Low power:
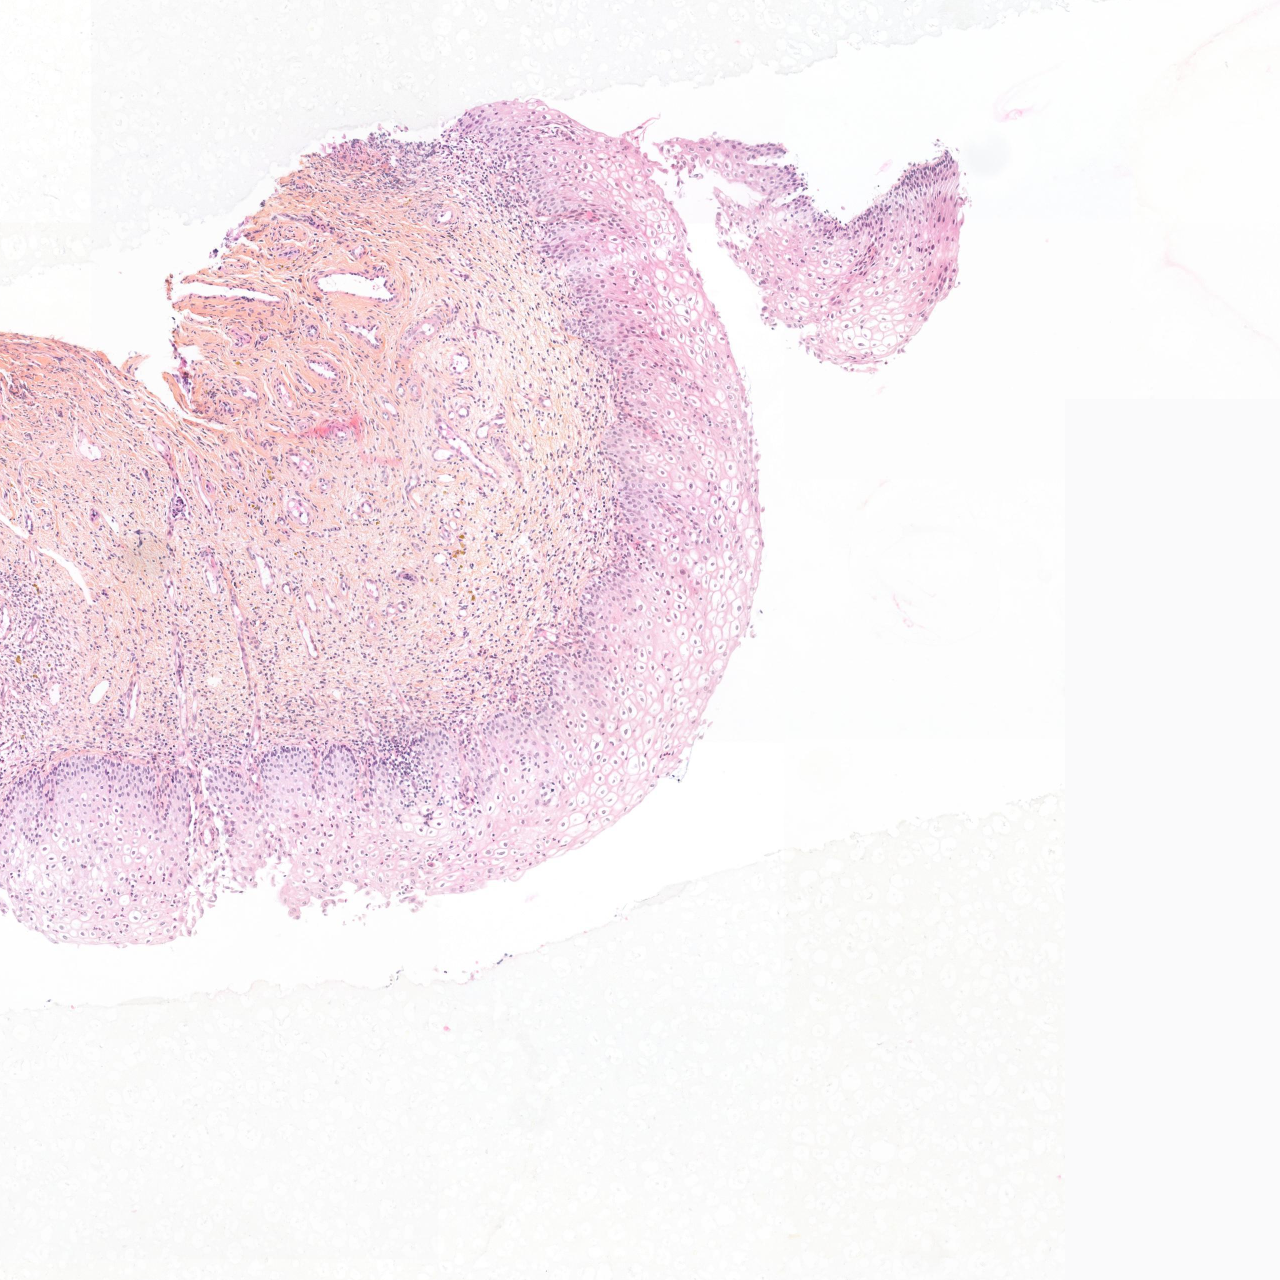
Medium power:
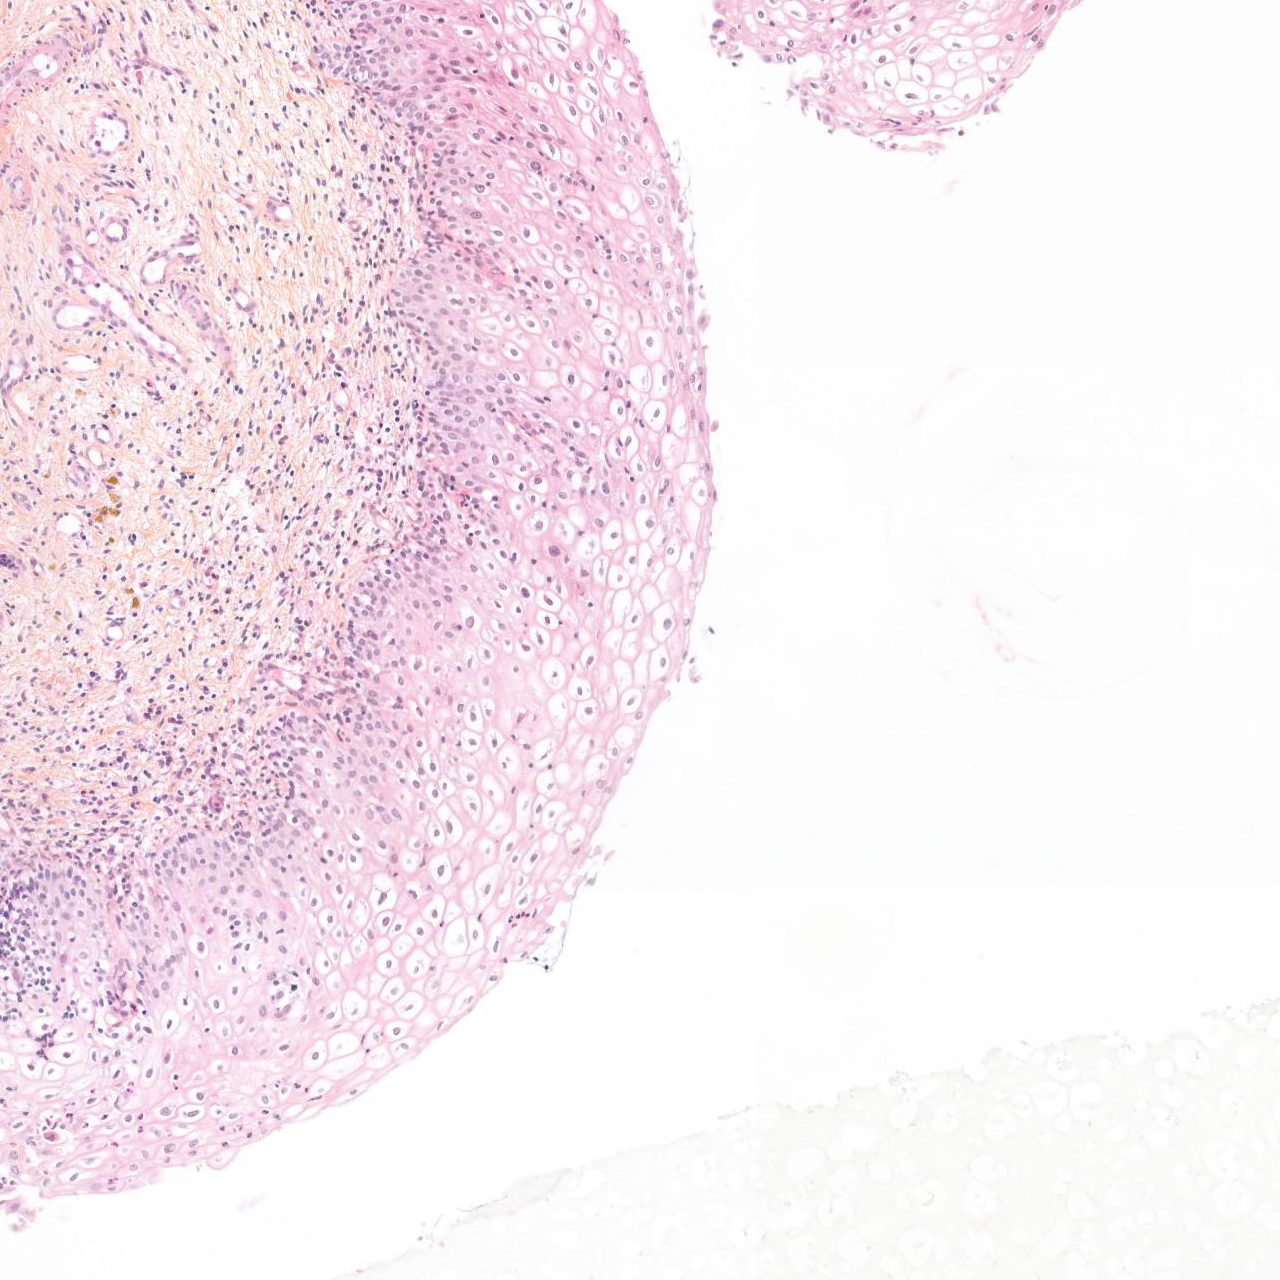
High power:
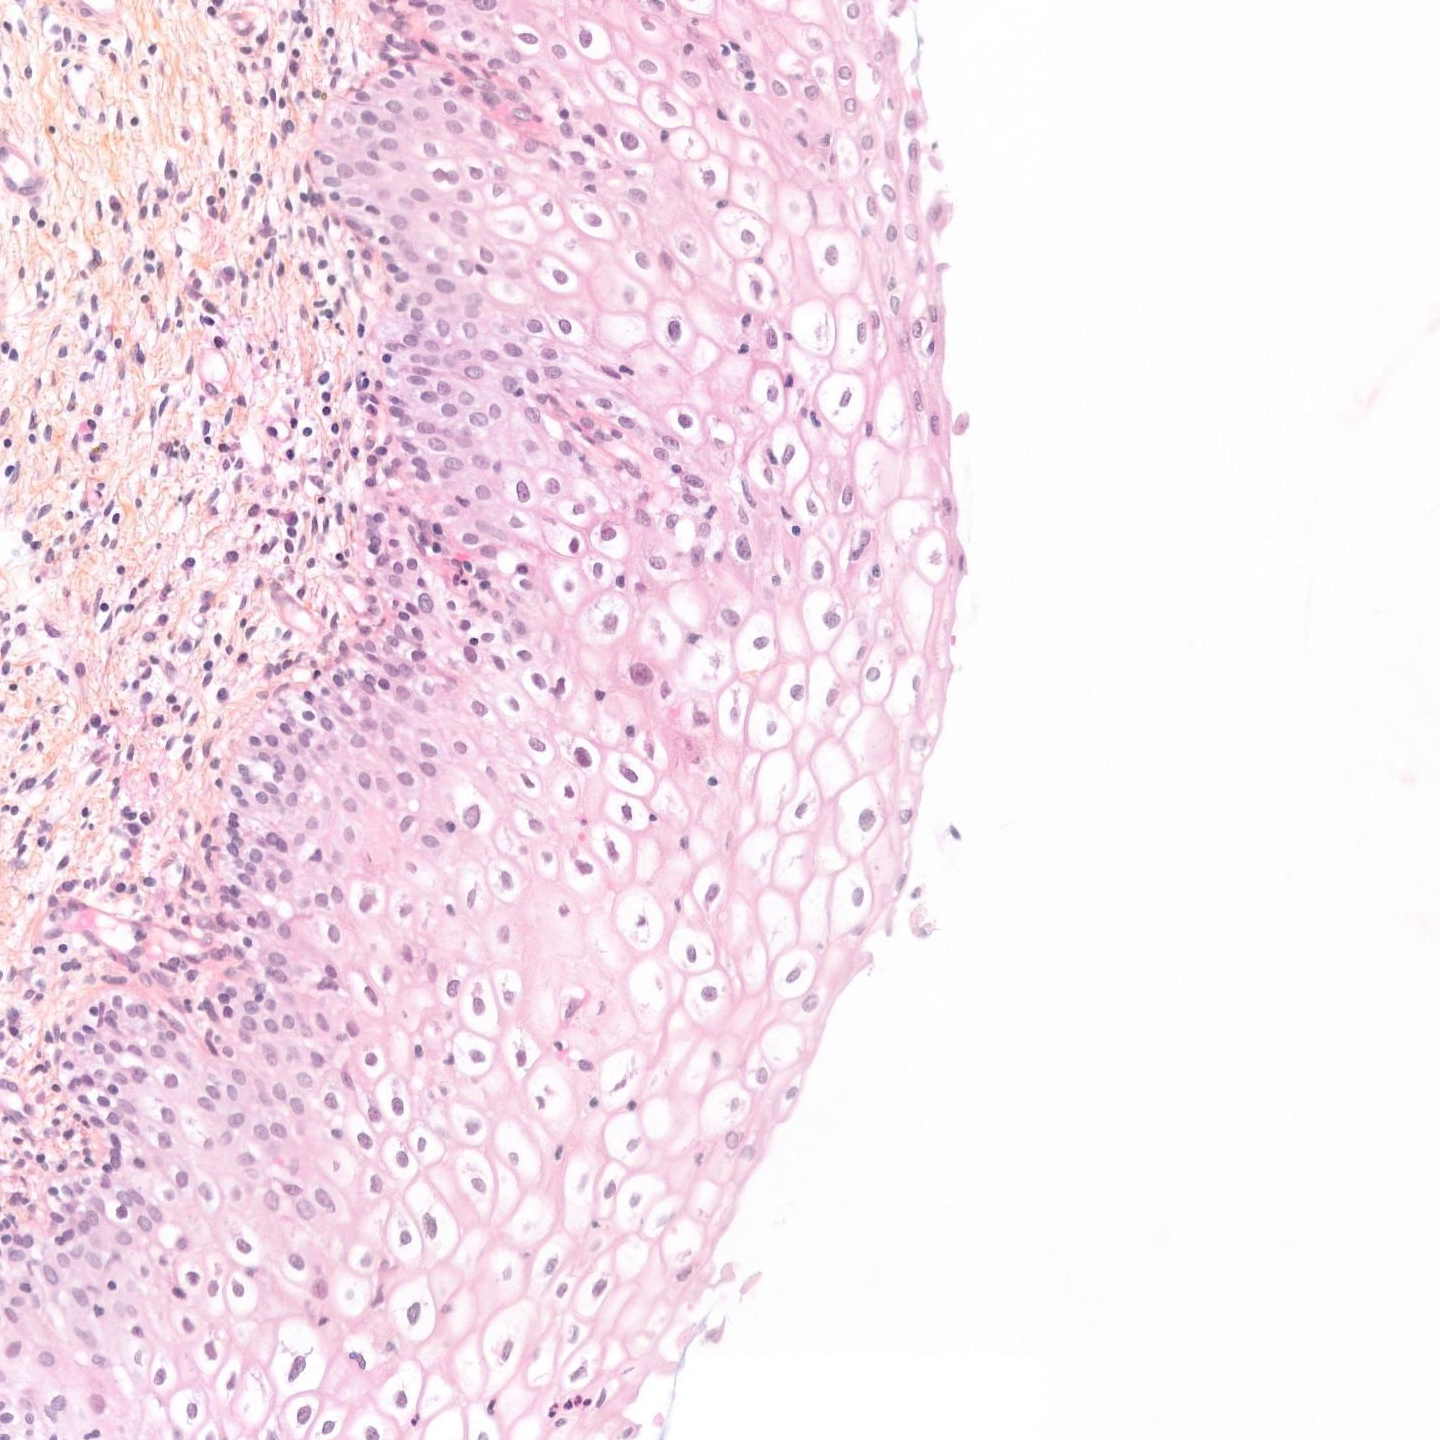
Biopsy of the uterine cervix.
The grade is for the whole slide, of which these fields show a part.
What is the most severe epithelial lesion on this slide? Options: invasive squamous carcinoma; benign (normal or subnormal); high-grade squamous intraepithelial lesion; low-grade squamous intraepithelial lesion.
Low-grade squamous intraepithelial lesion.